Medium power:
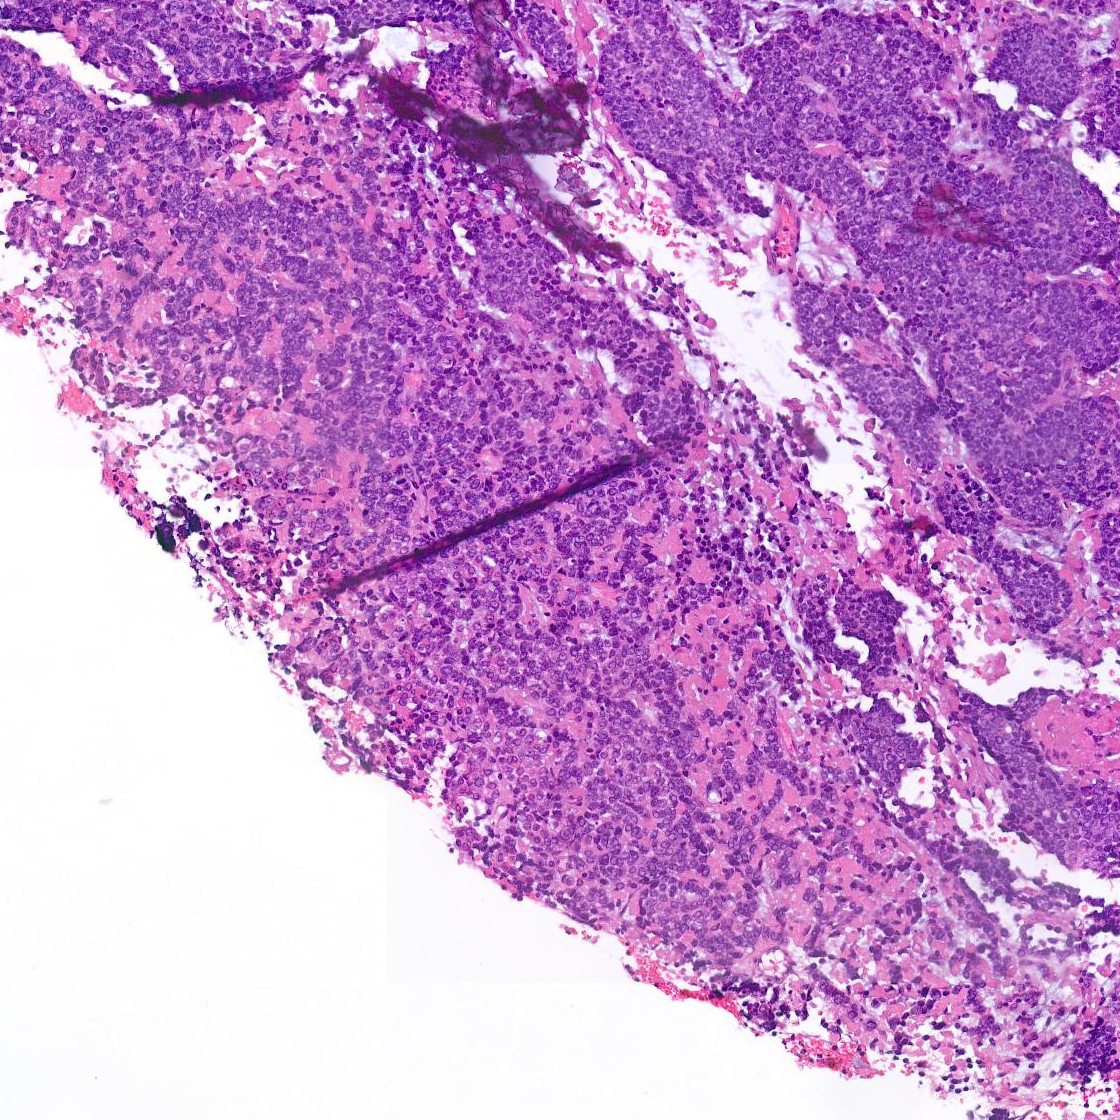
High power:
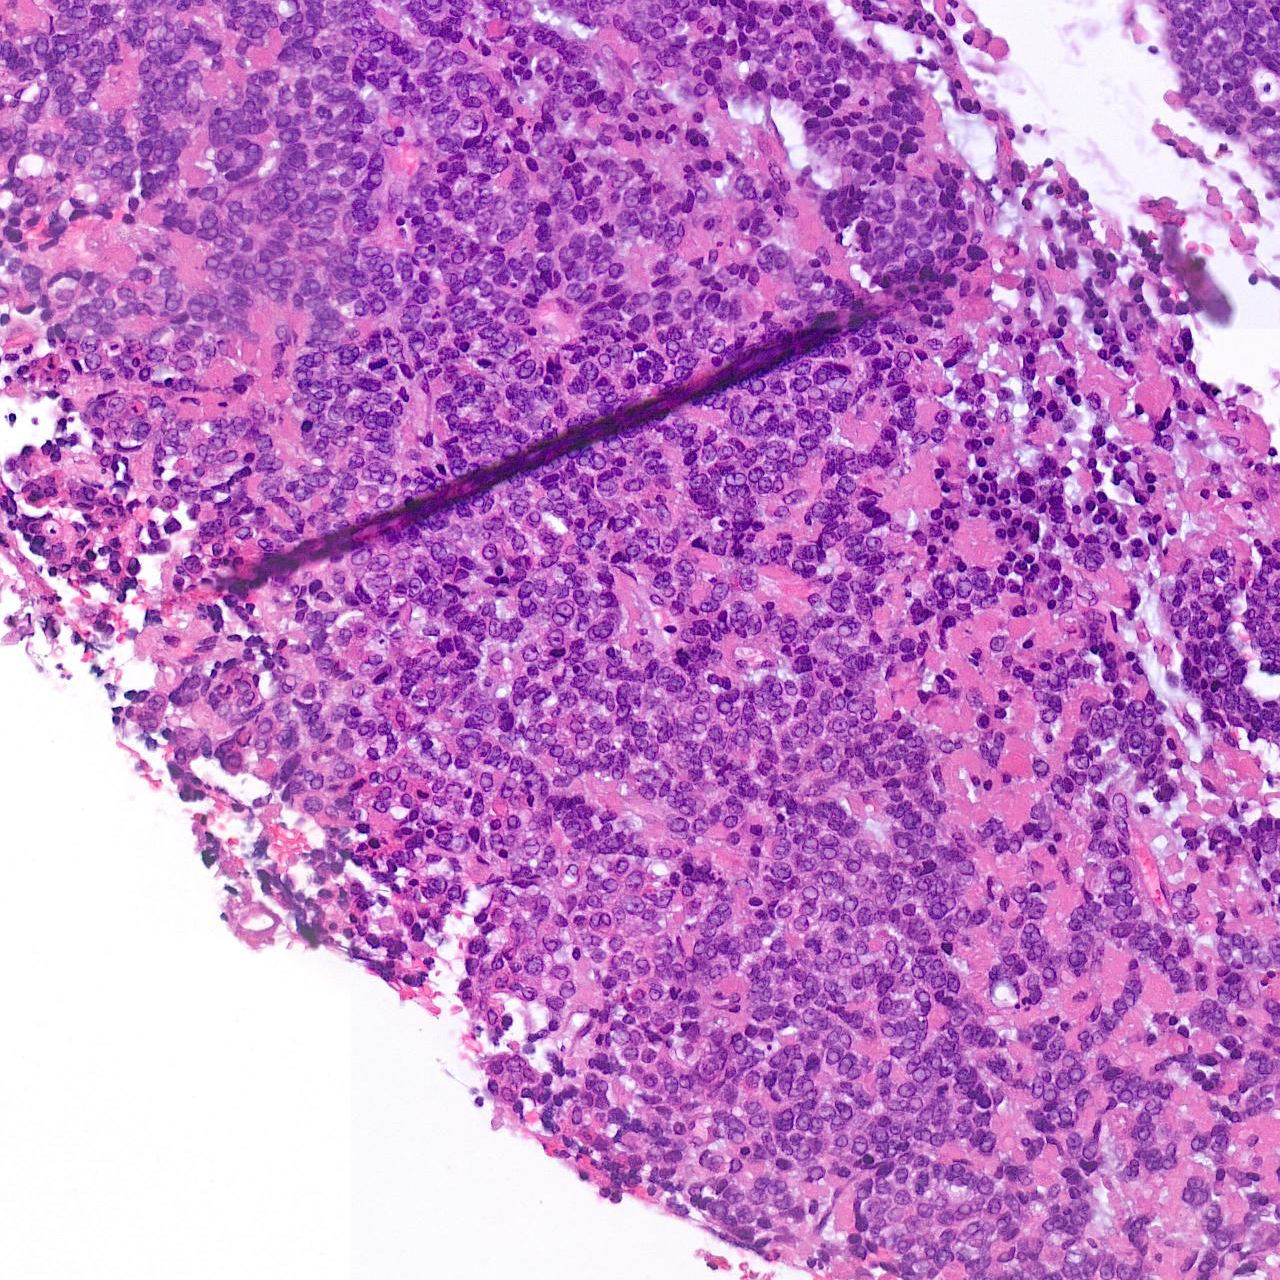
Biopsy of the uterine cervix.
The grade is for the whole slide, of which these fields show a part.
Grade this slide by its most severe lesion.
Invasive cancer (squamous carcinoma).